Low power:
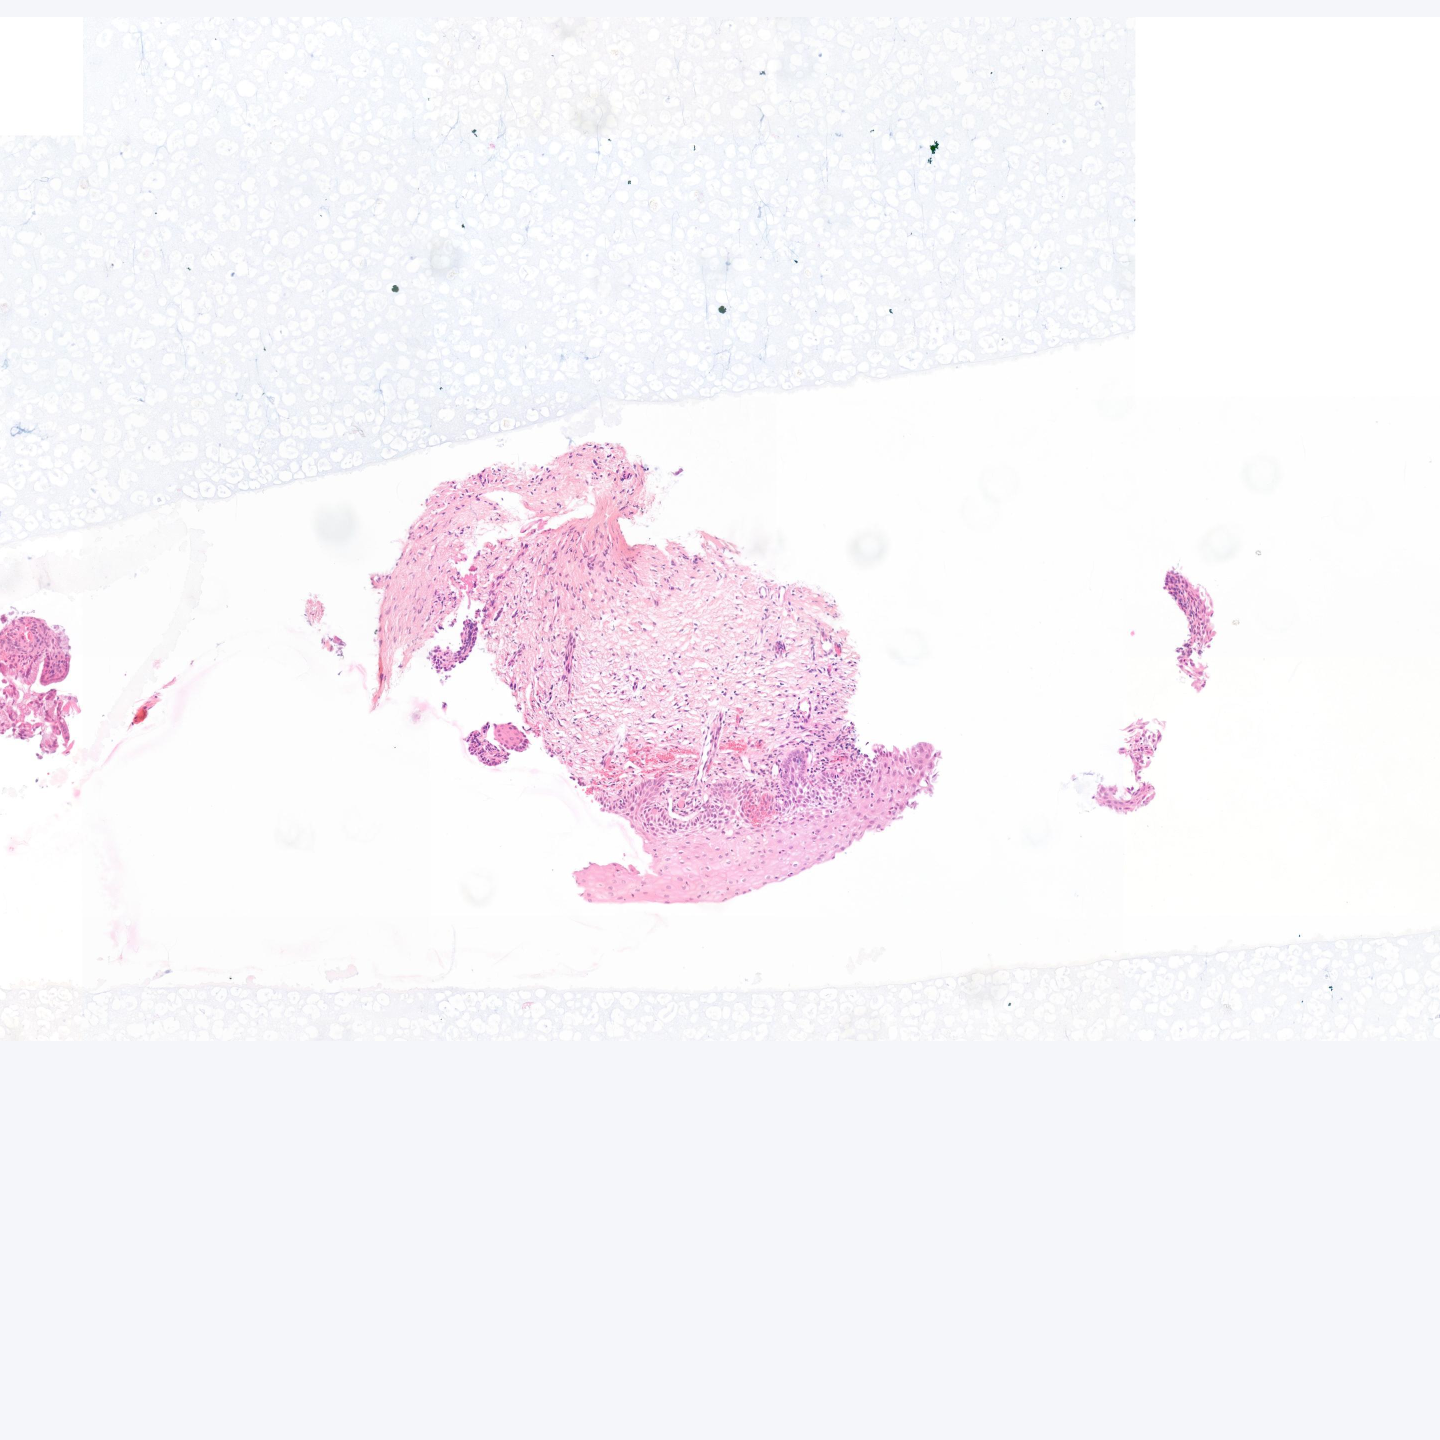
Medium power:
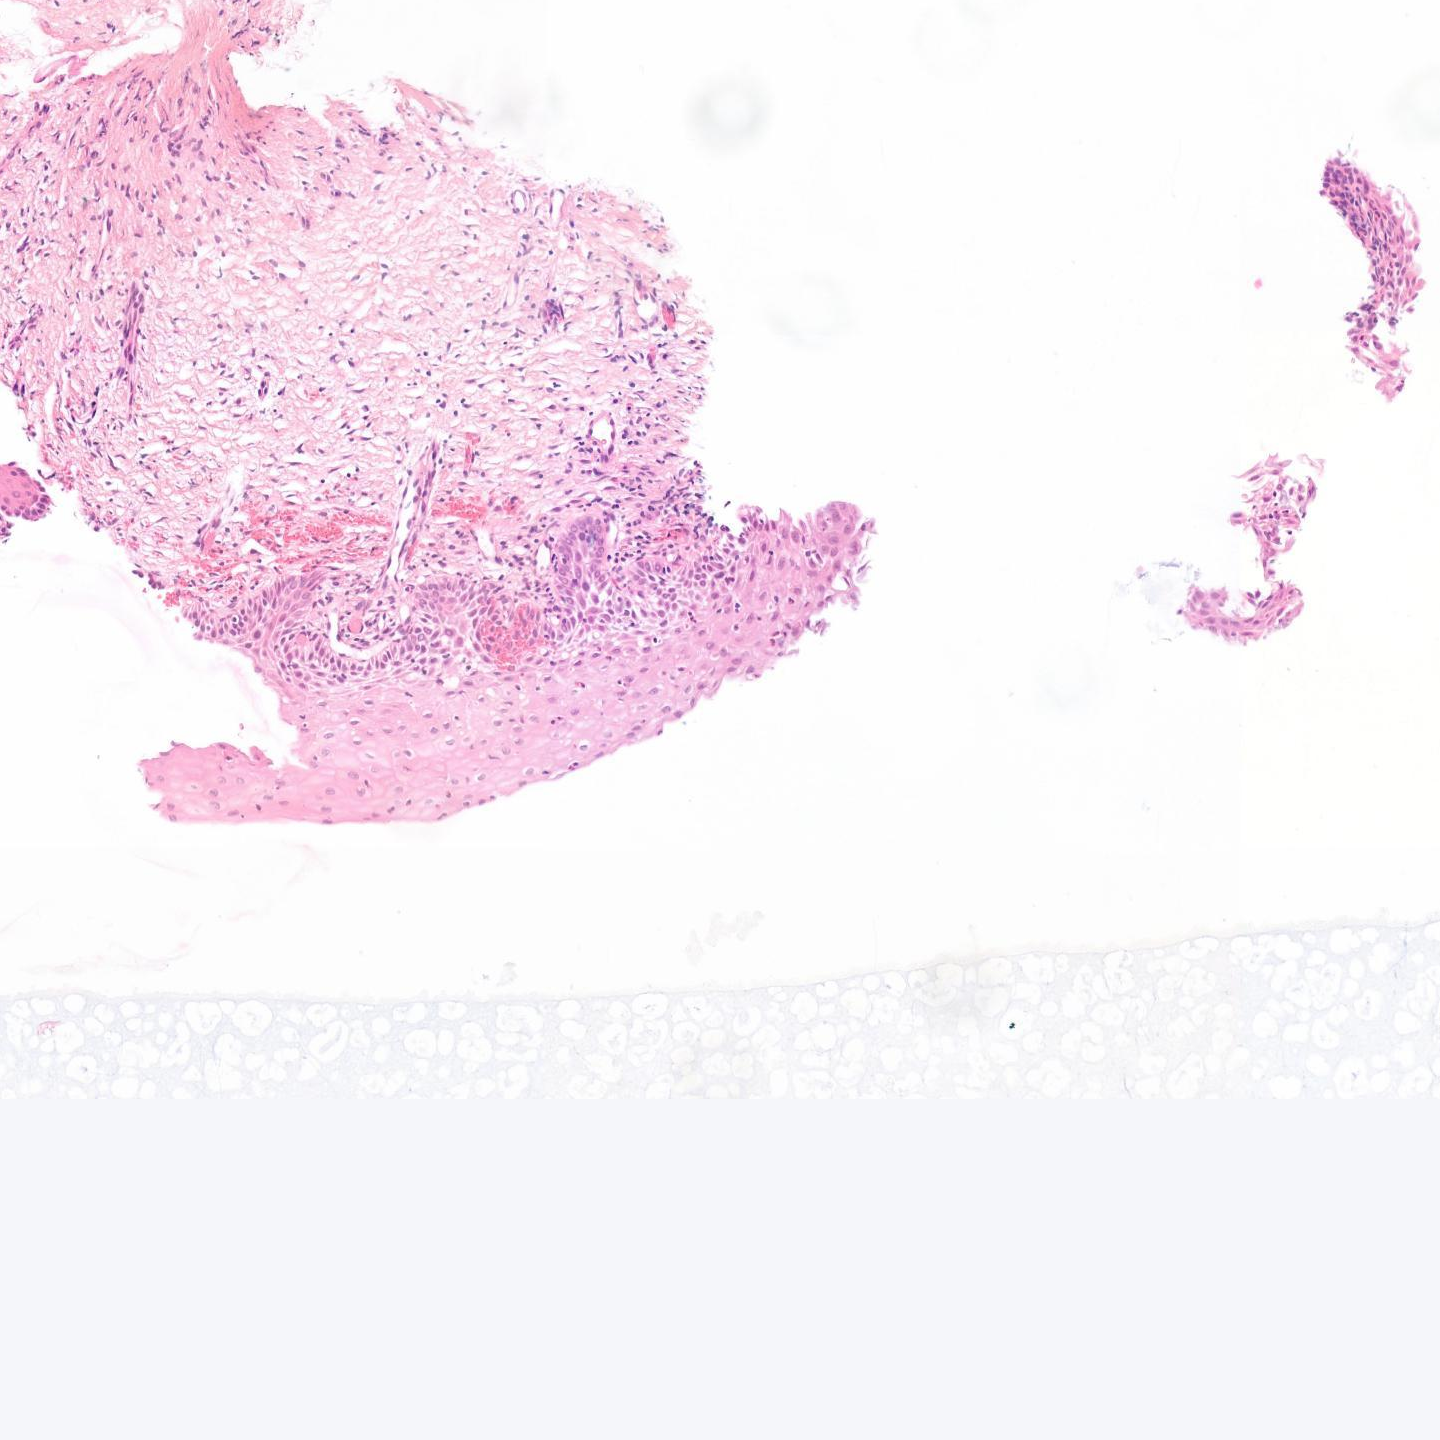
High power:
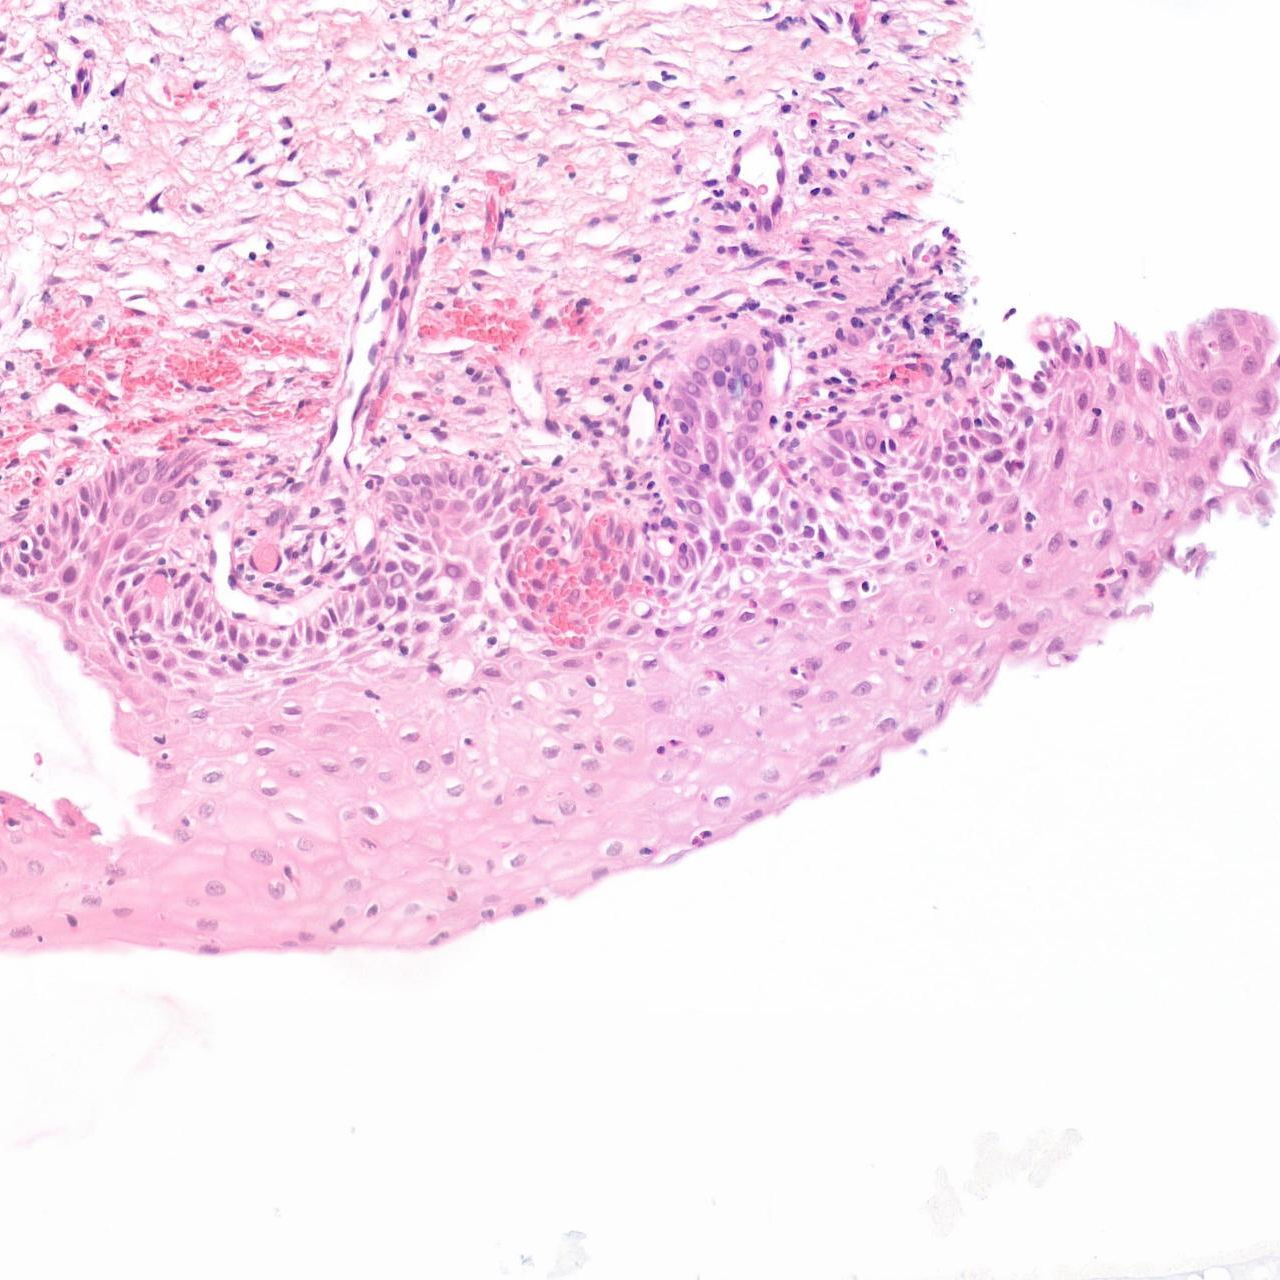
Biopsy of the uterine cervix.
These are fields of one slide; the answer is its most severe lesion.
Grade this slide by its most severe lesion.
Slide grade: benign.